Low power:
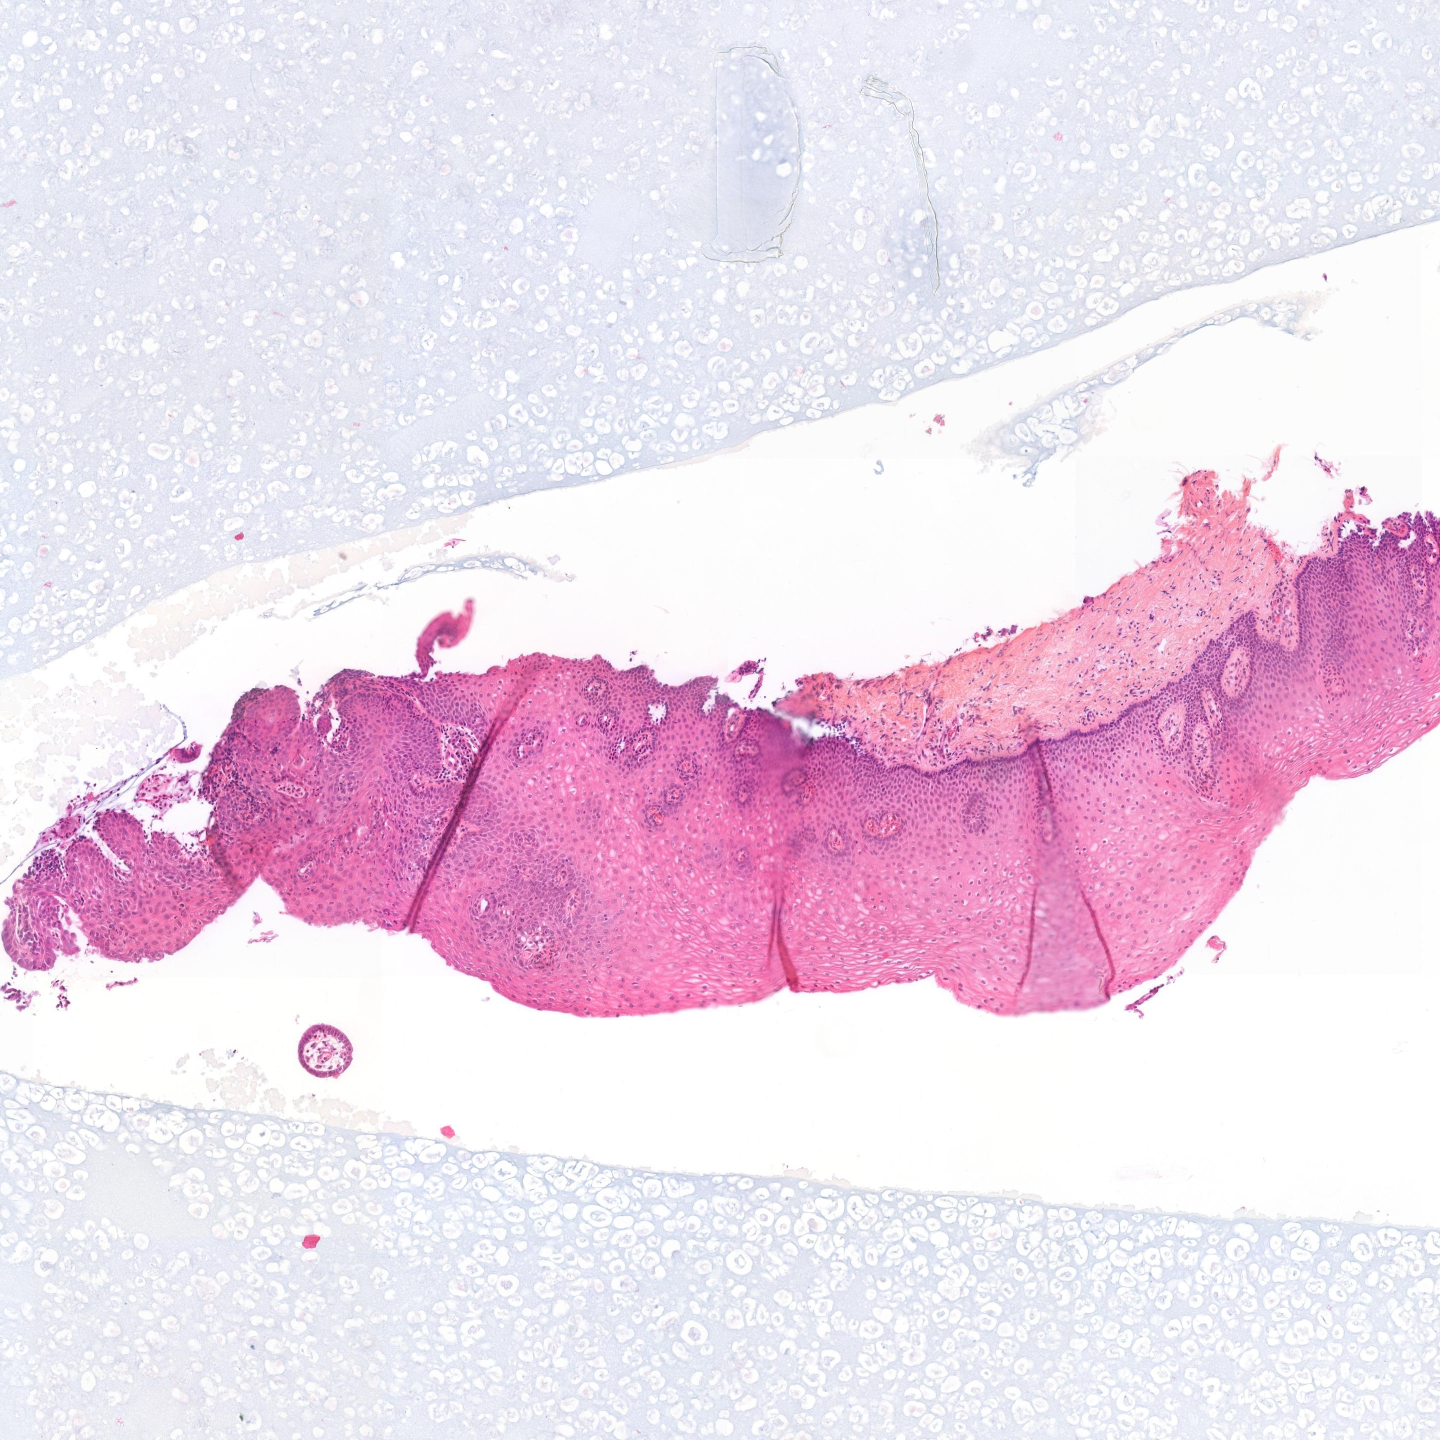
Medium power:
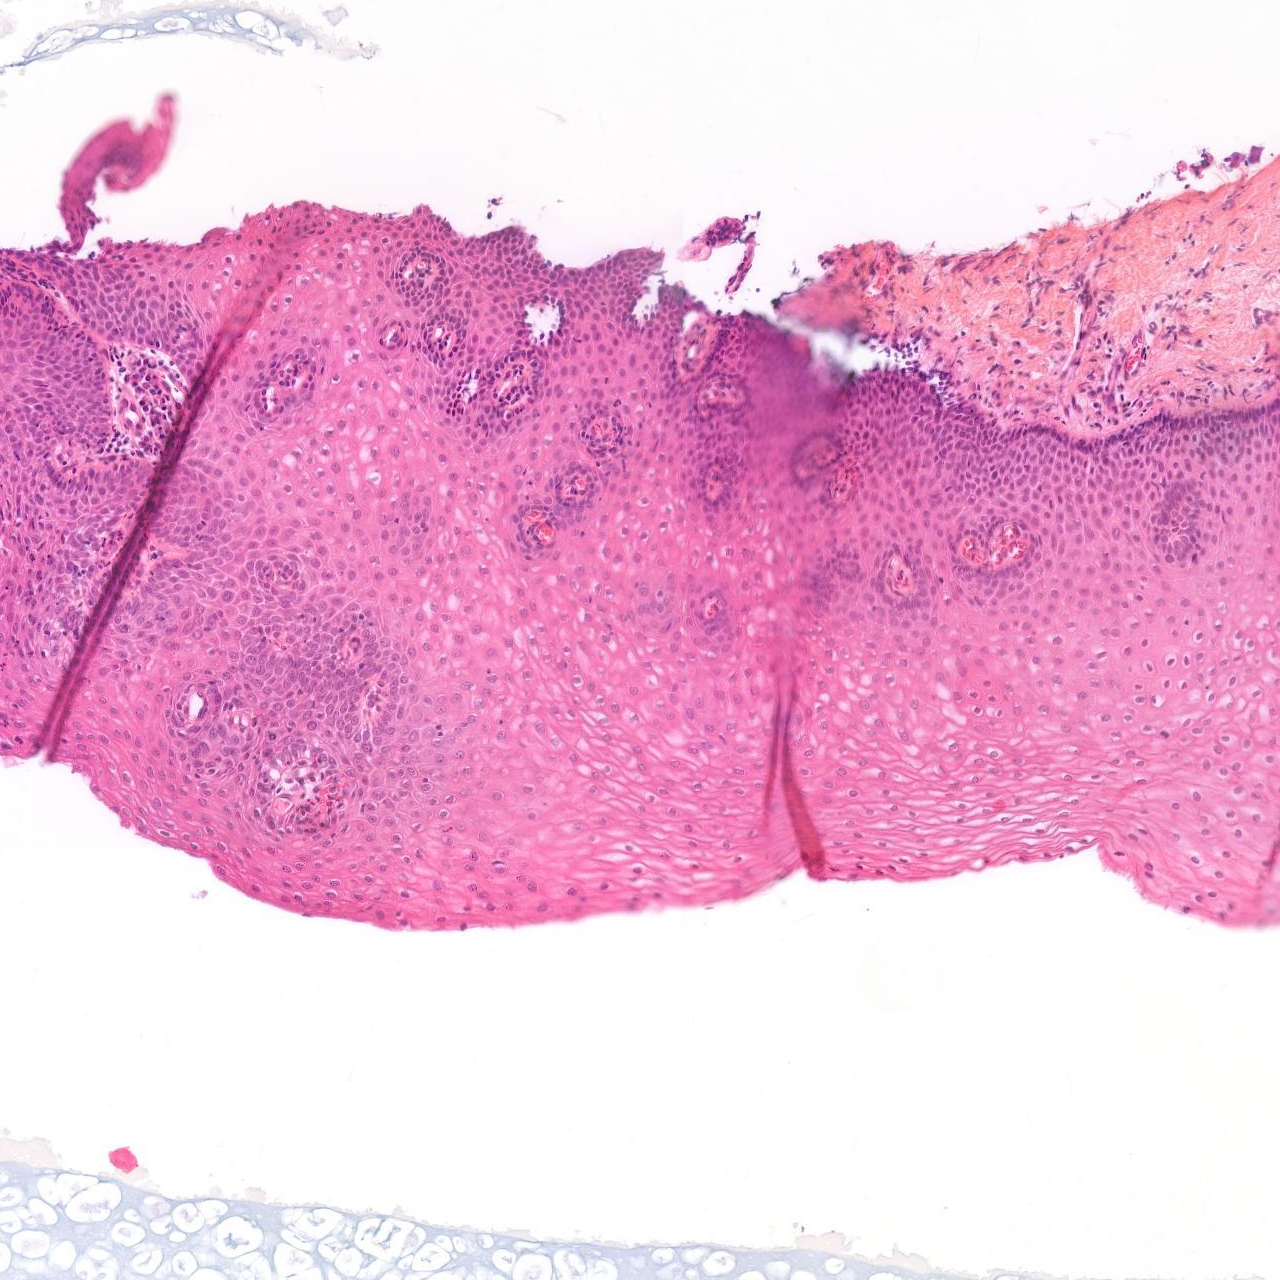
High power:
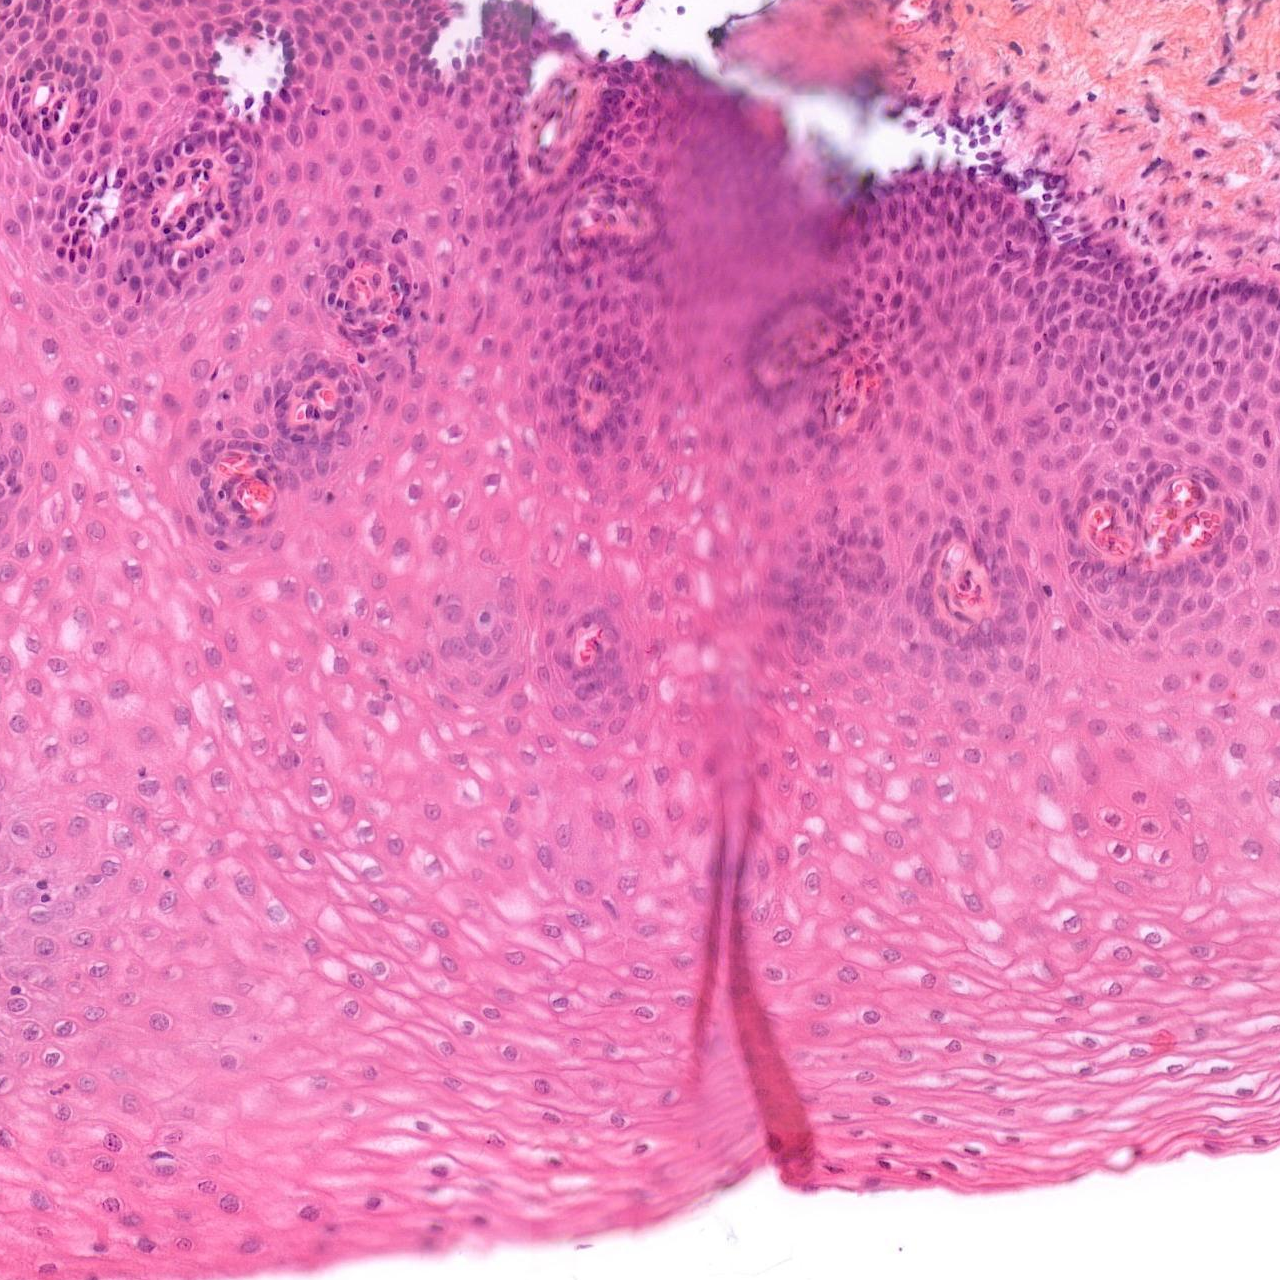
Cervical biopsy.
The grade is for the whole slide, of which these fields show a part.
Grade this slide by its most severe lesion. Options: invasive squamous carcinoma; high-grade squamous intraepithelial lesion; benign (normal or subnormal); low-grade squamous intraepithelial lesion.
Low-grade squamous intraepithelial lesion.